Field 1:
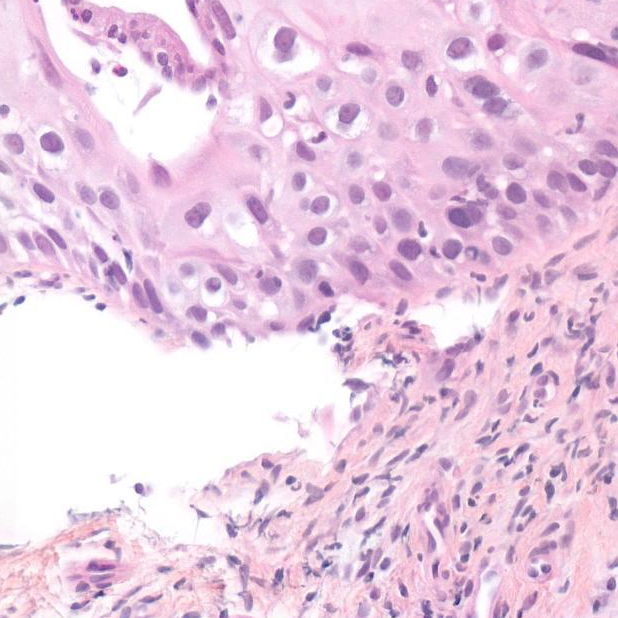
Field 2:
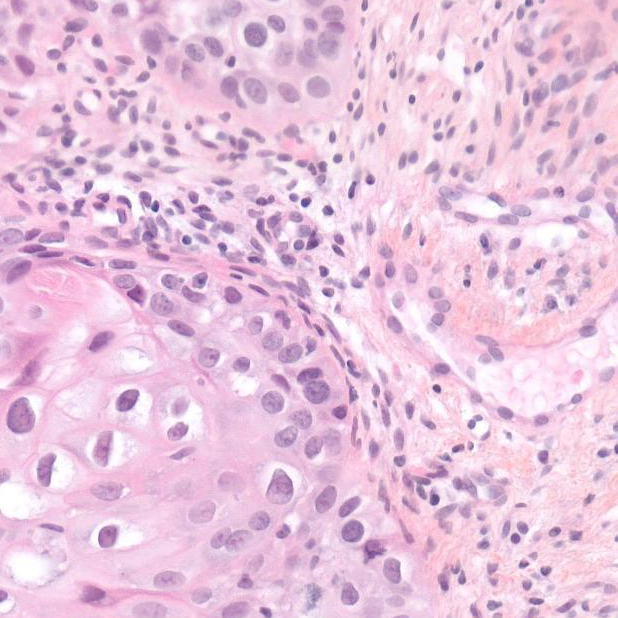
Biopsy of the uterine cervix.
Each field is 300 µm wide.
Field 1: low-grade squamous intraepithelial lesion.
Field 2: low-grade squamous intraepithelial lesion.